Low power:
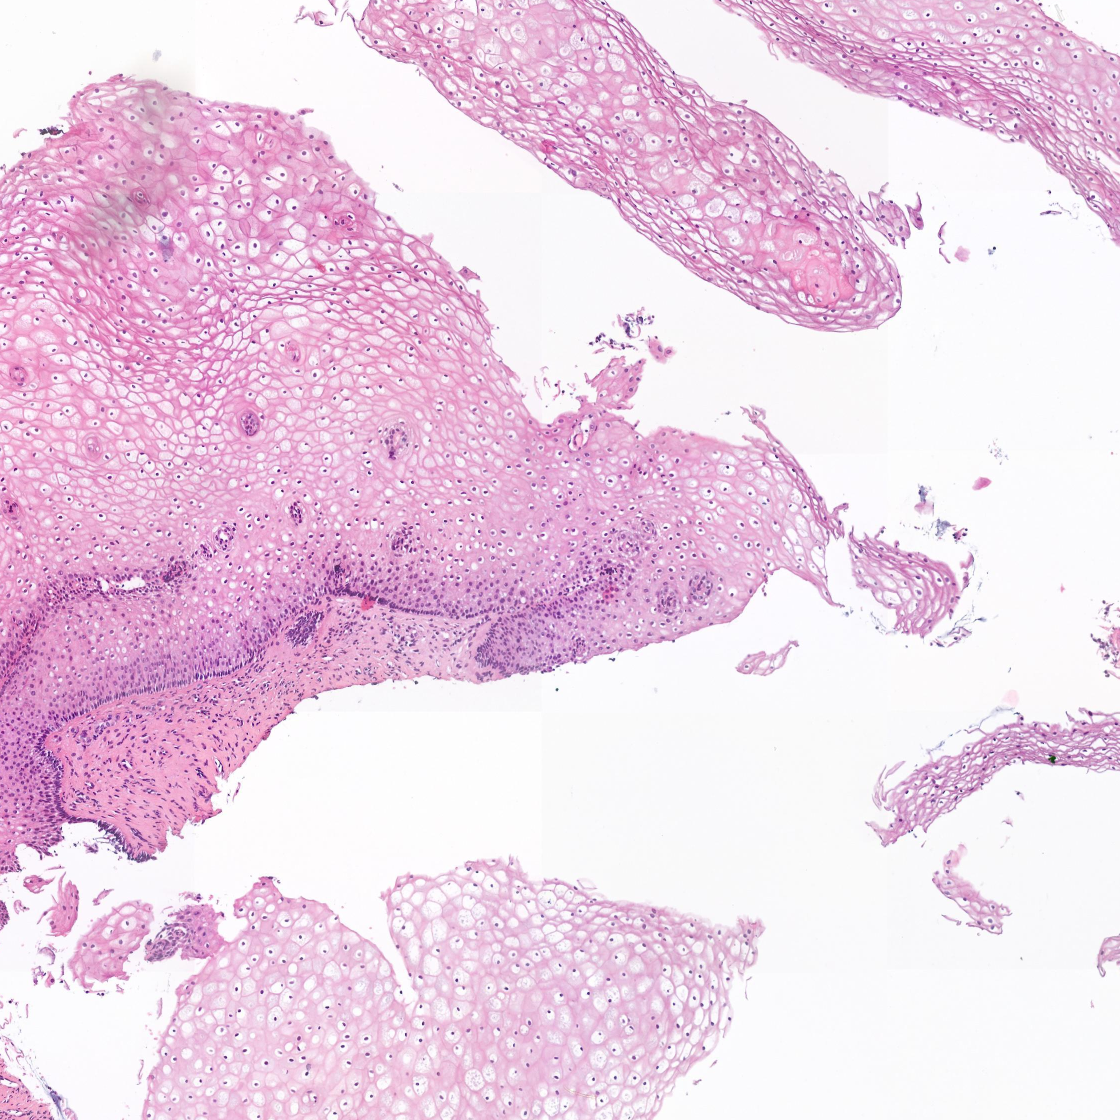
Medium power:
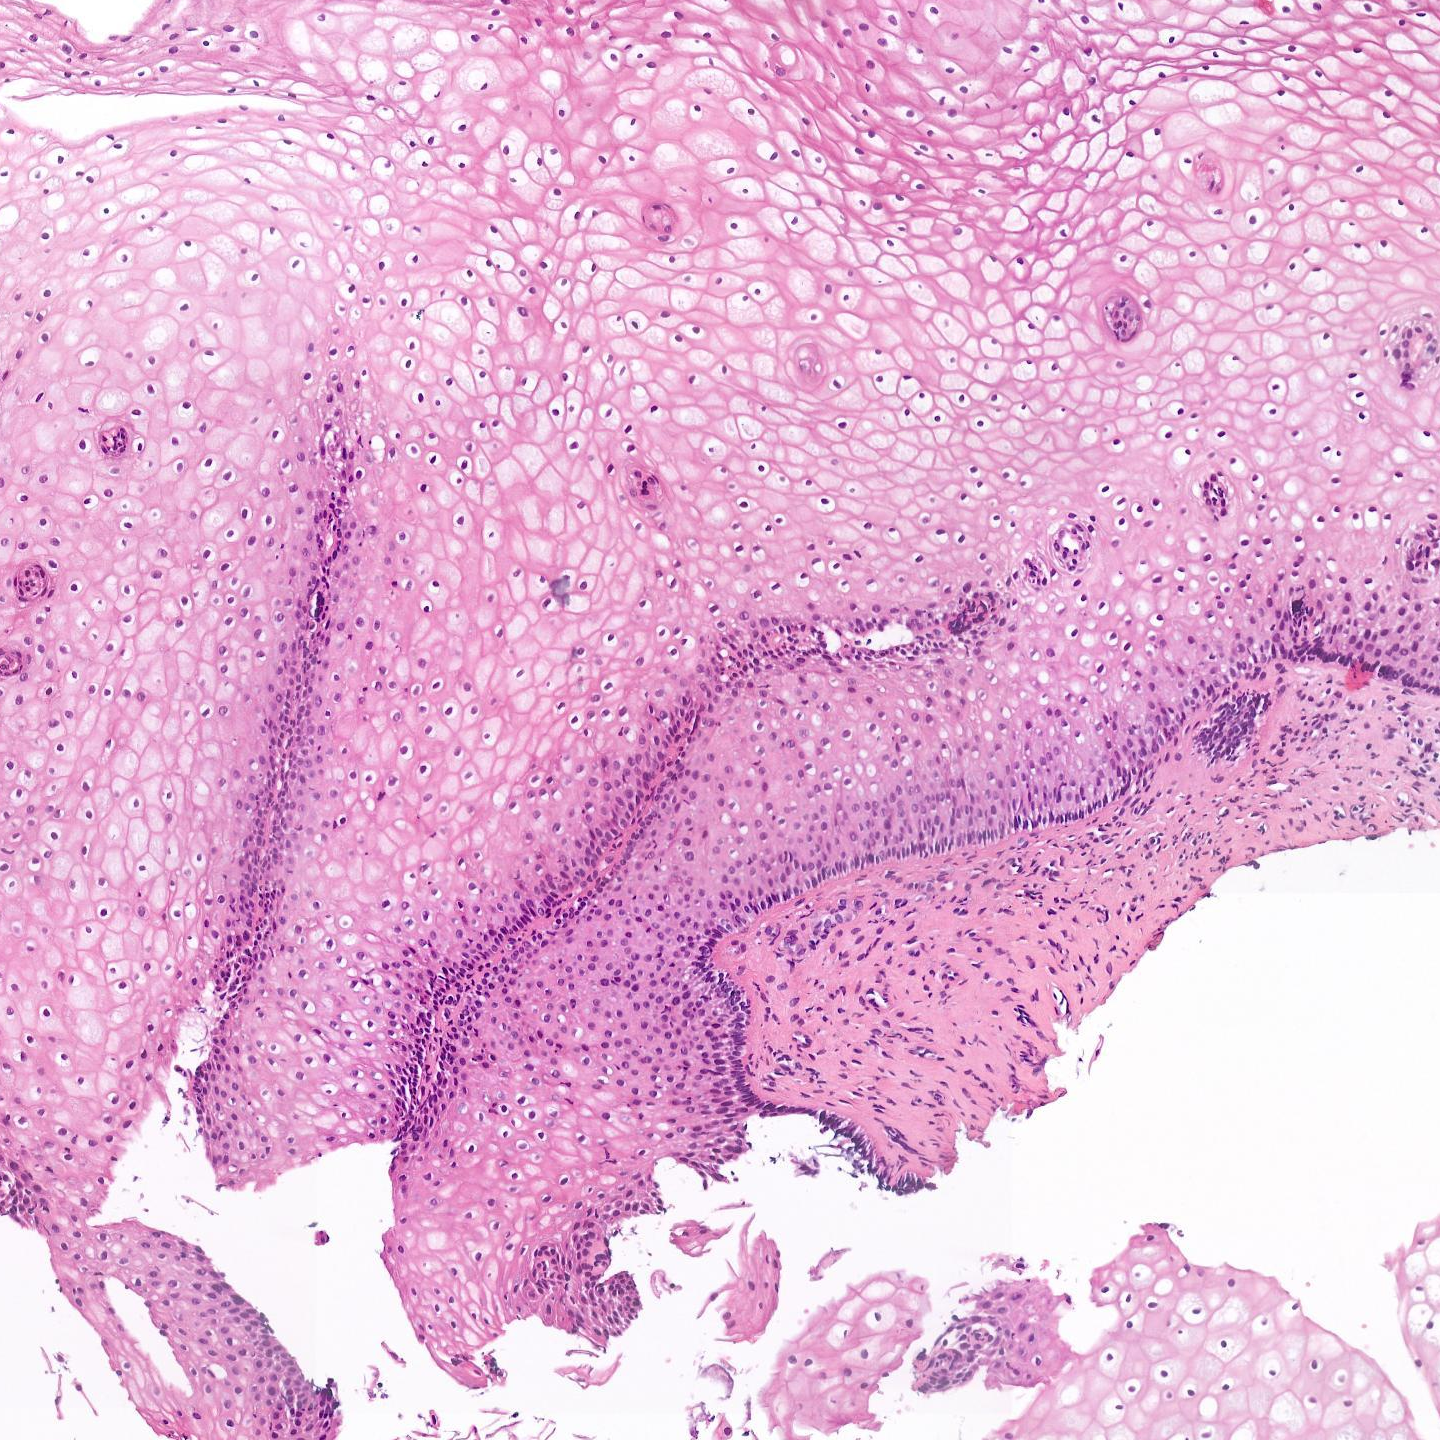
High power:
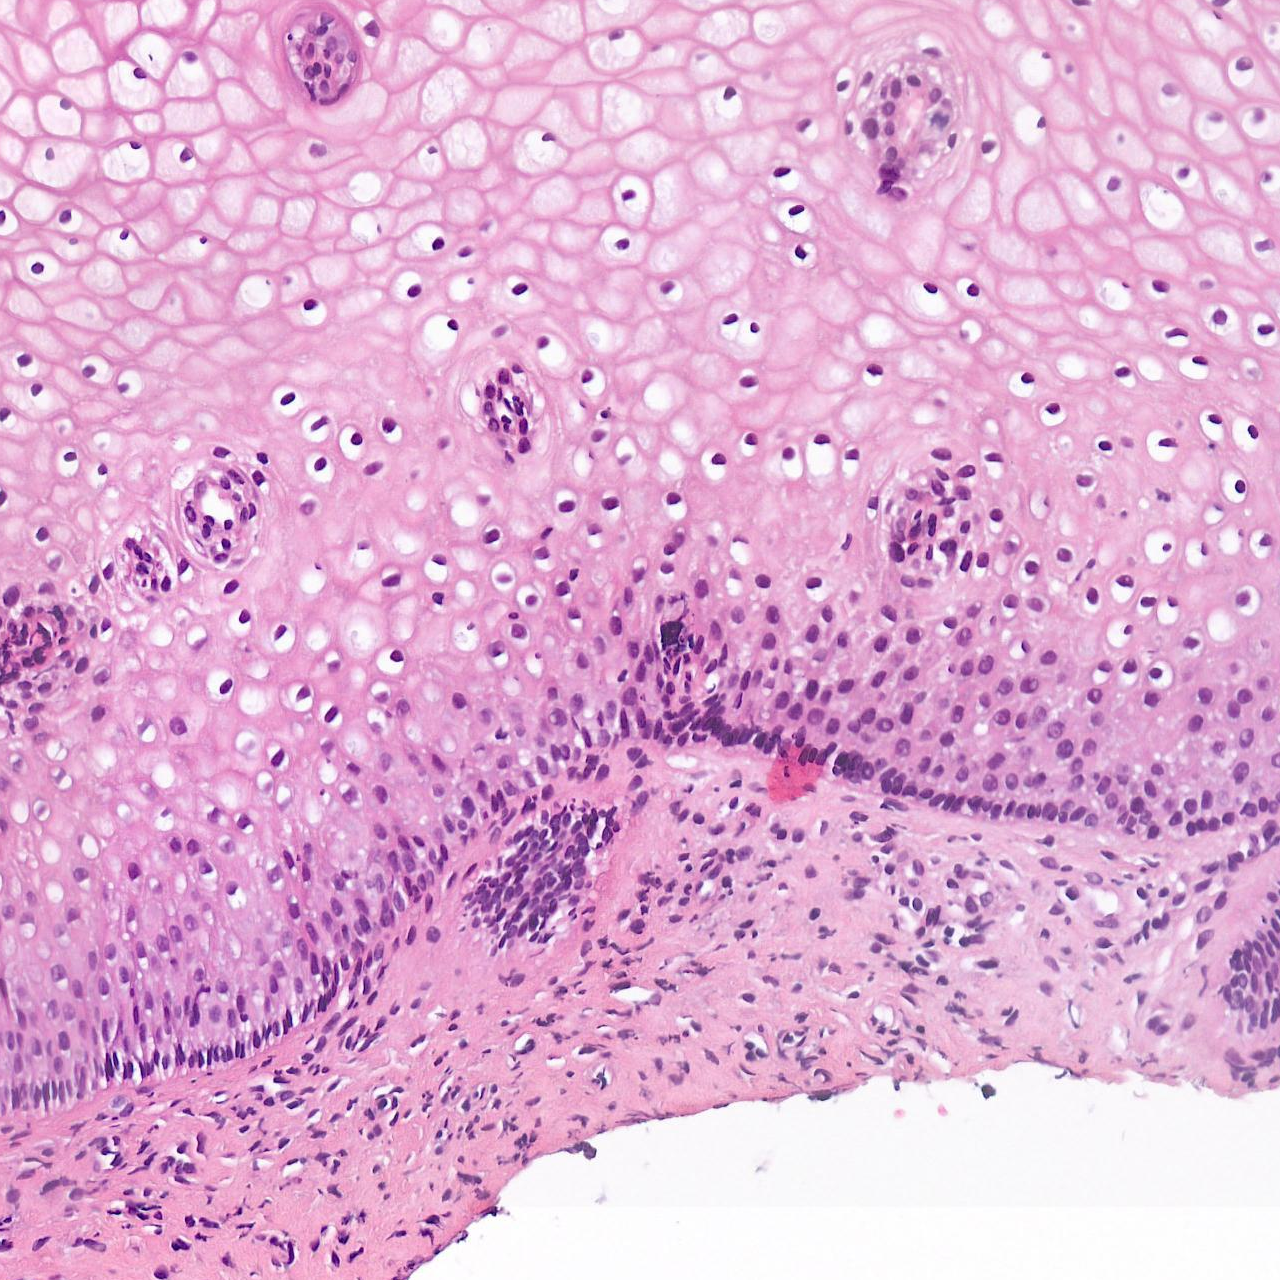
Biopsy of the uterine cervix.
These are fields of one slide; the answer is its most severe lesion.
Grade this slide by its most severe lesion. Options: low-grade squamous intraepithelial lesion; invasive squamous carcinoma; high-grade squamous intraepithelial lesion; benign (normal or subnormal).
Benign (normal or subnormal).